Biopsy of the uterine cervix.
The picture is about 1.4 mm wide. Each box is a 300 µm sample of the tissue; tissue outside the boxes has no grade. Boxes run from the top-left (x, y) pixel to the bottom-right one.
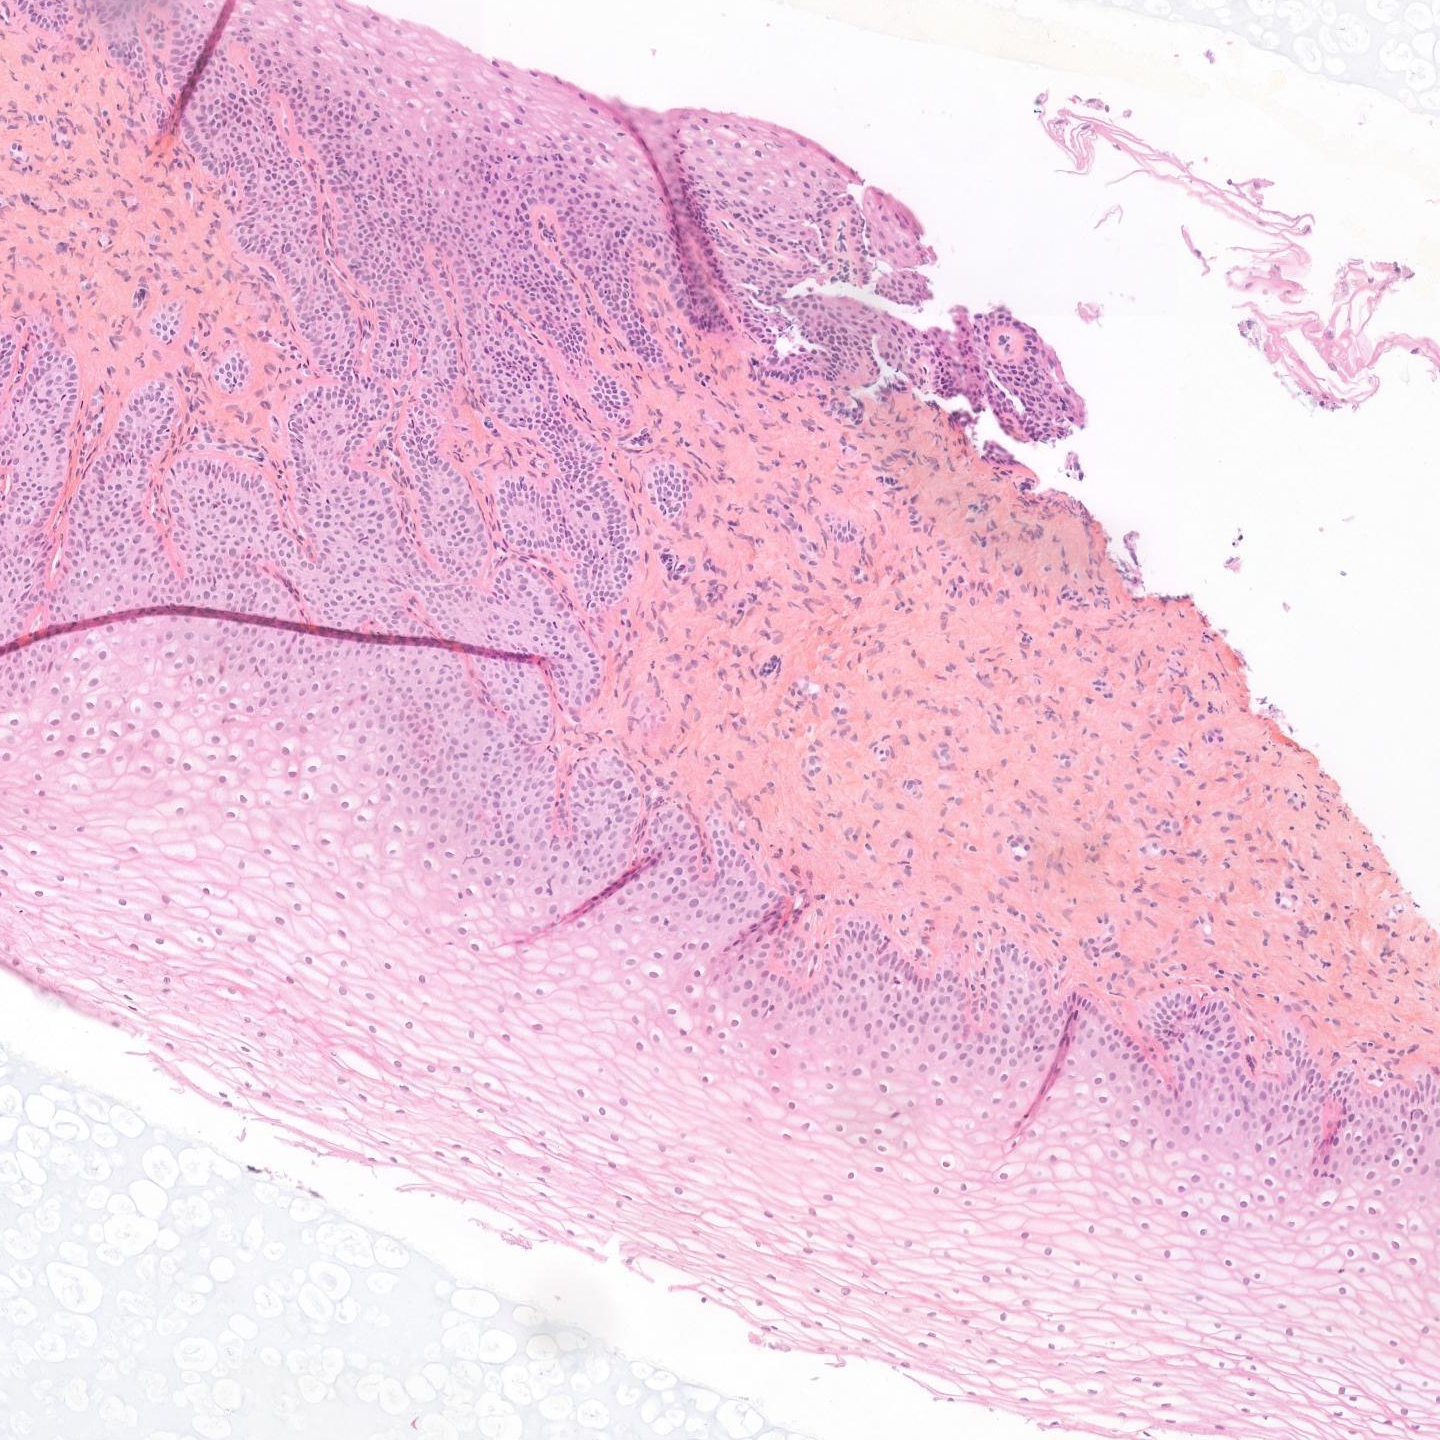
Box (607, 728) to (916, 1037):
Benign (normal or subnormal).
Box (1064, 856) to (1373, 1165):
Benign (normal or subnormal).